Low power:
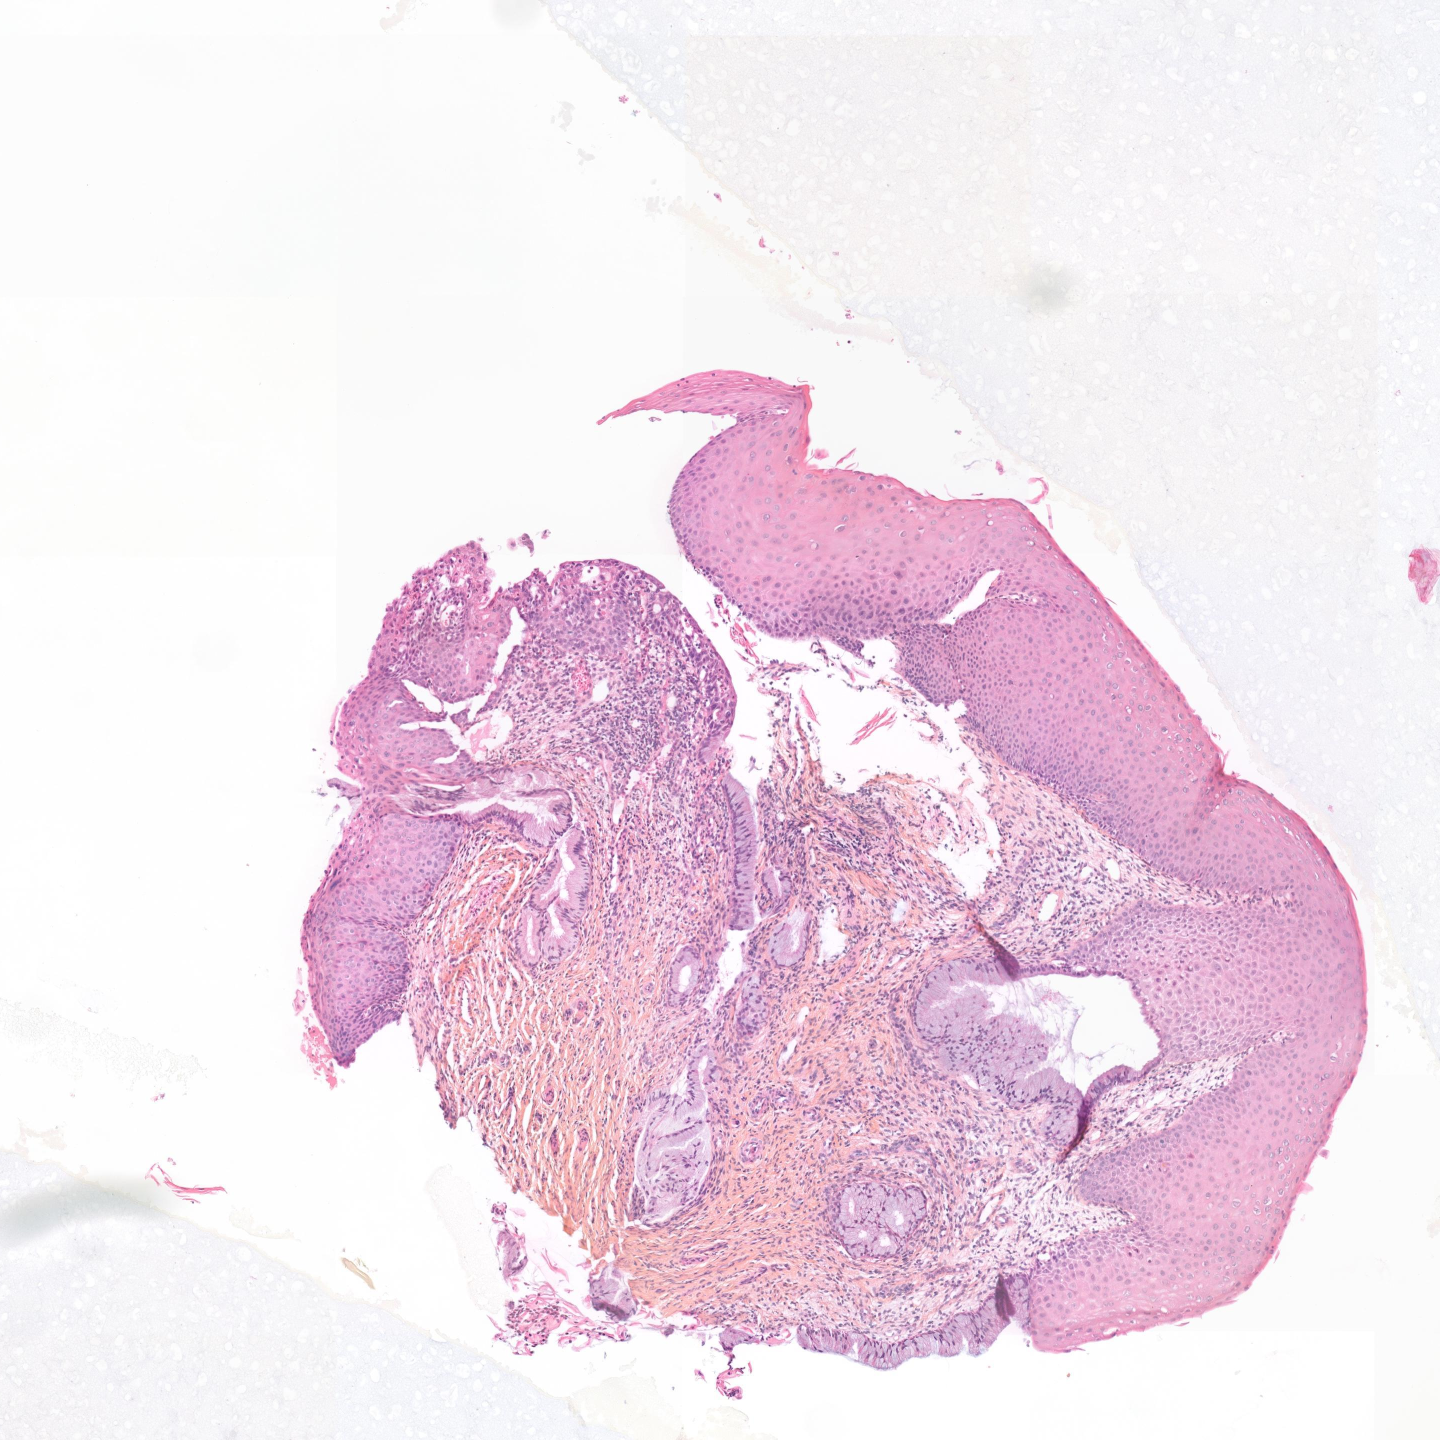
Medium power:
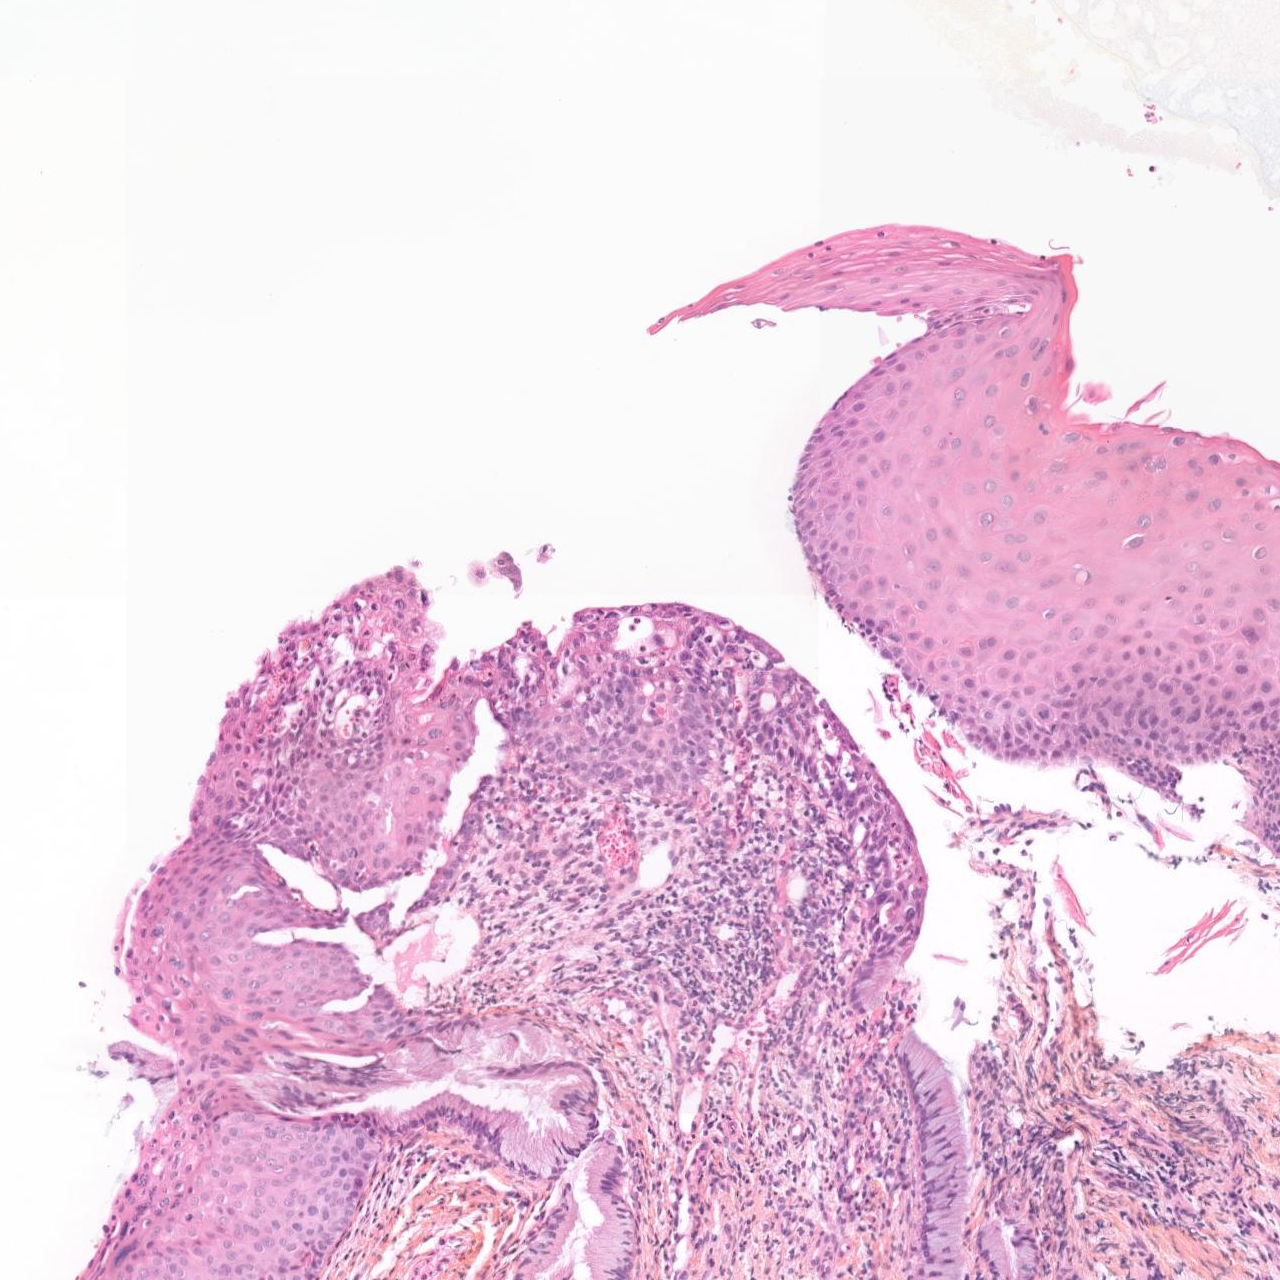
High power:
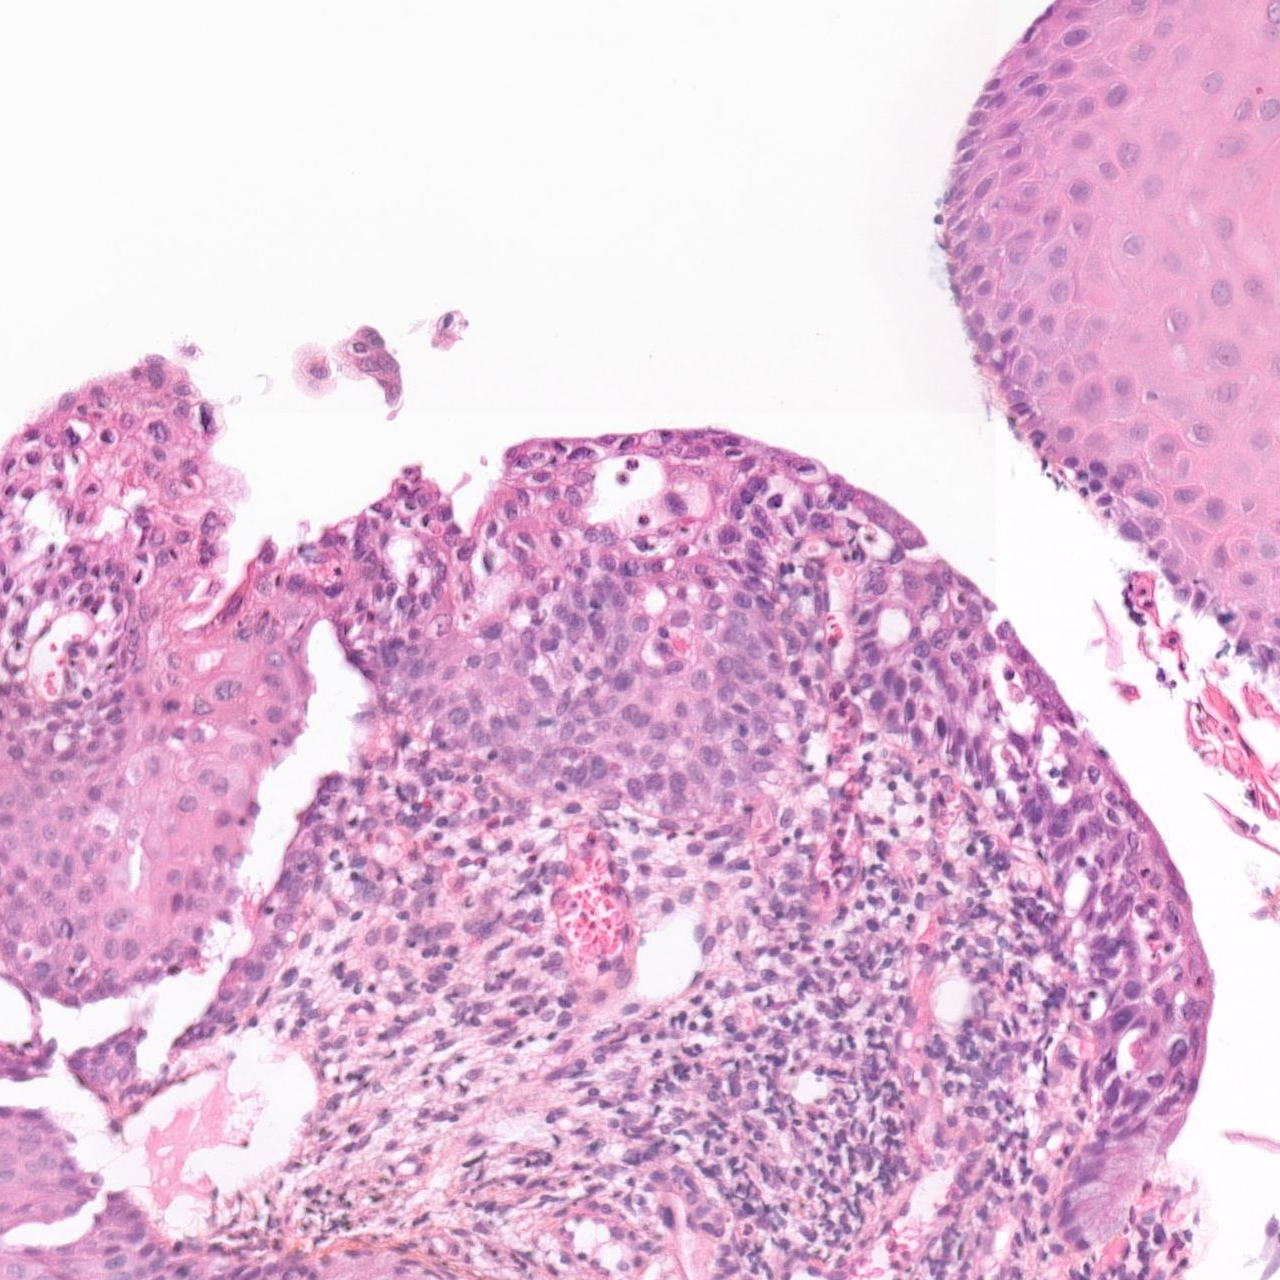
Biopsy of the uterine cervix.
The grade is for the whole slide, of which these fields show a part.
High-grade squamous intraepithelial lesion.